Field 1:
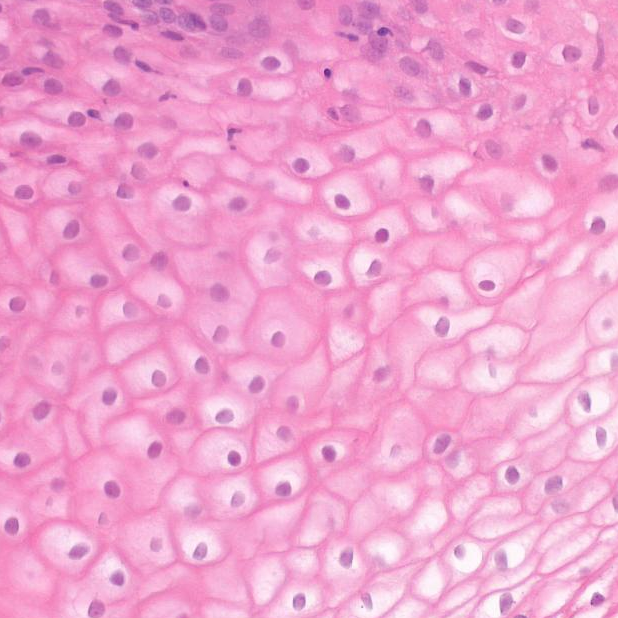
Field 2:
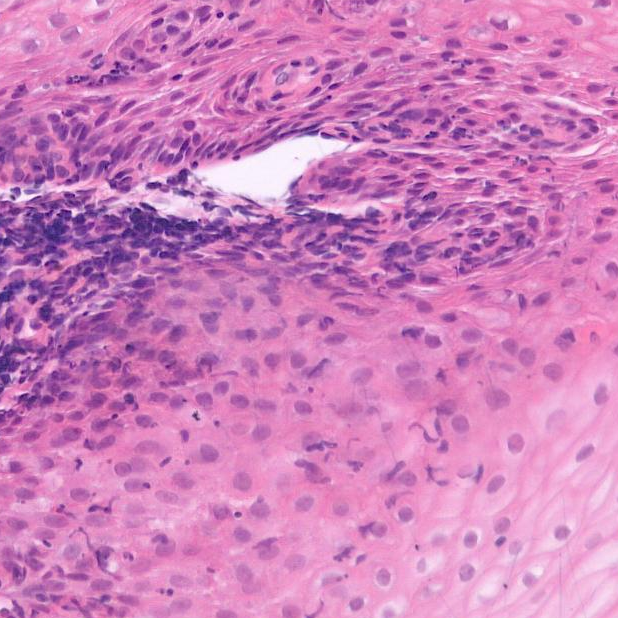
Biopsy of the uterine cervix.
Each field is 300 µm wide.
Field 1: benign.
Field 2: benign.